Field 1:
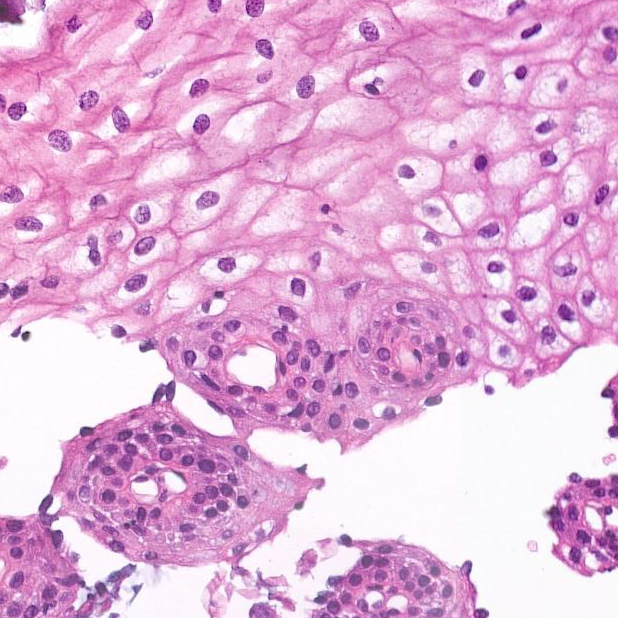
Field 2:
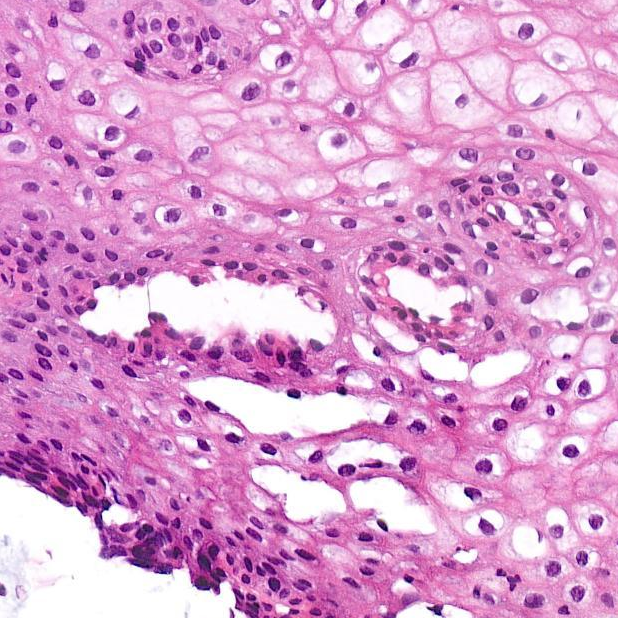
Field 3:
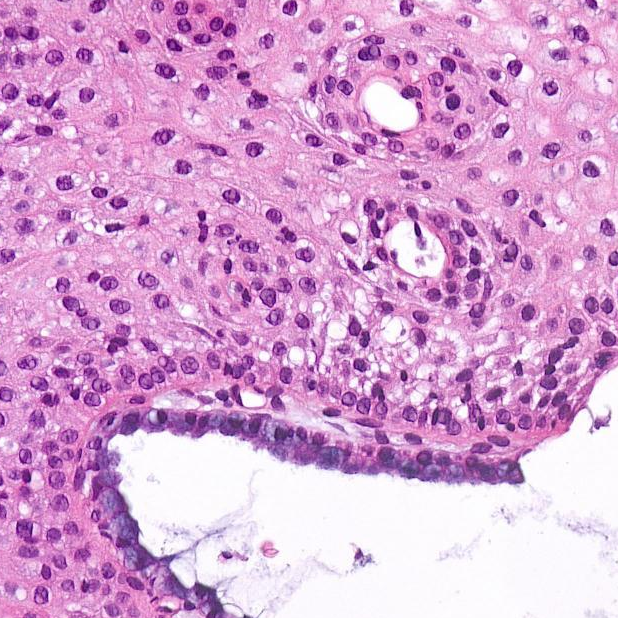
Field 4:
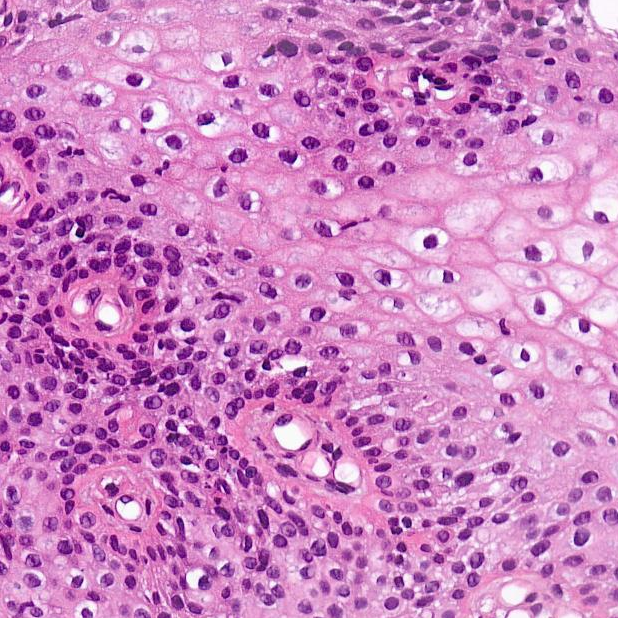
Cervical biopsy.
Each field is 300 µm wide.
Field 1: benign.
Field 2: benign.
Field 3: benign.
Field 4: benign.